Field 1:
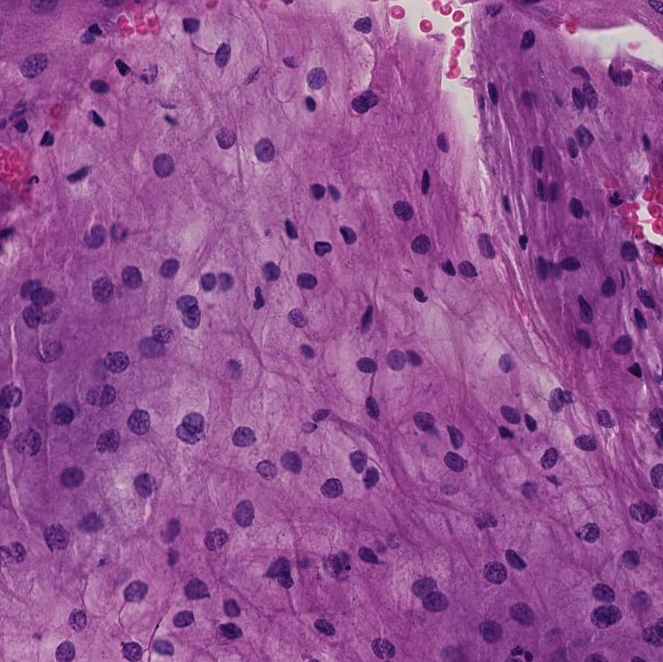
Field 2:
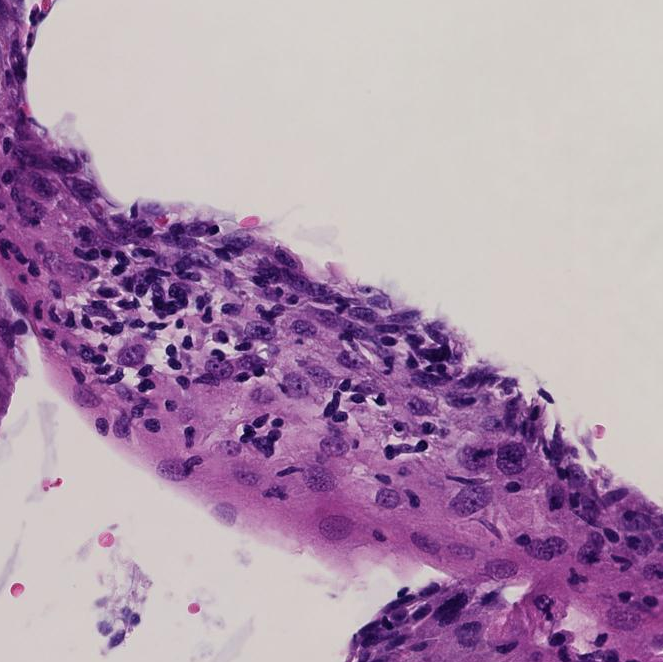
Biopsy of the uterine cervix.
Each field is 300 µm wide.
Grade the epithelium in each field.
Field 1: benign.
Field 2: benign.